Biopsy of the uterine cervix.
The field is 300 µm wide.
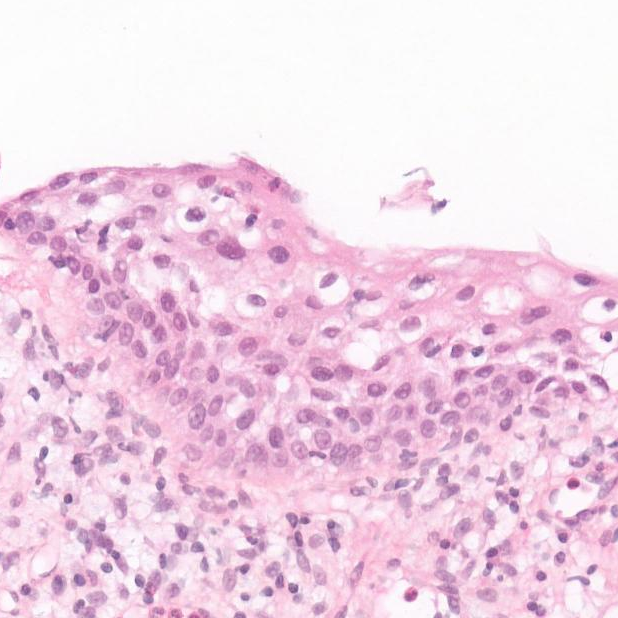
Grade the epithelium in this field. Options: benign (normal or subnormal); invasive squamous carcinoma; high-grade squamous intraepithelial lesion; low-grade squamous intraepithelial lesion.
Benign (normal or subnormal).